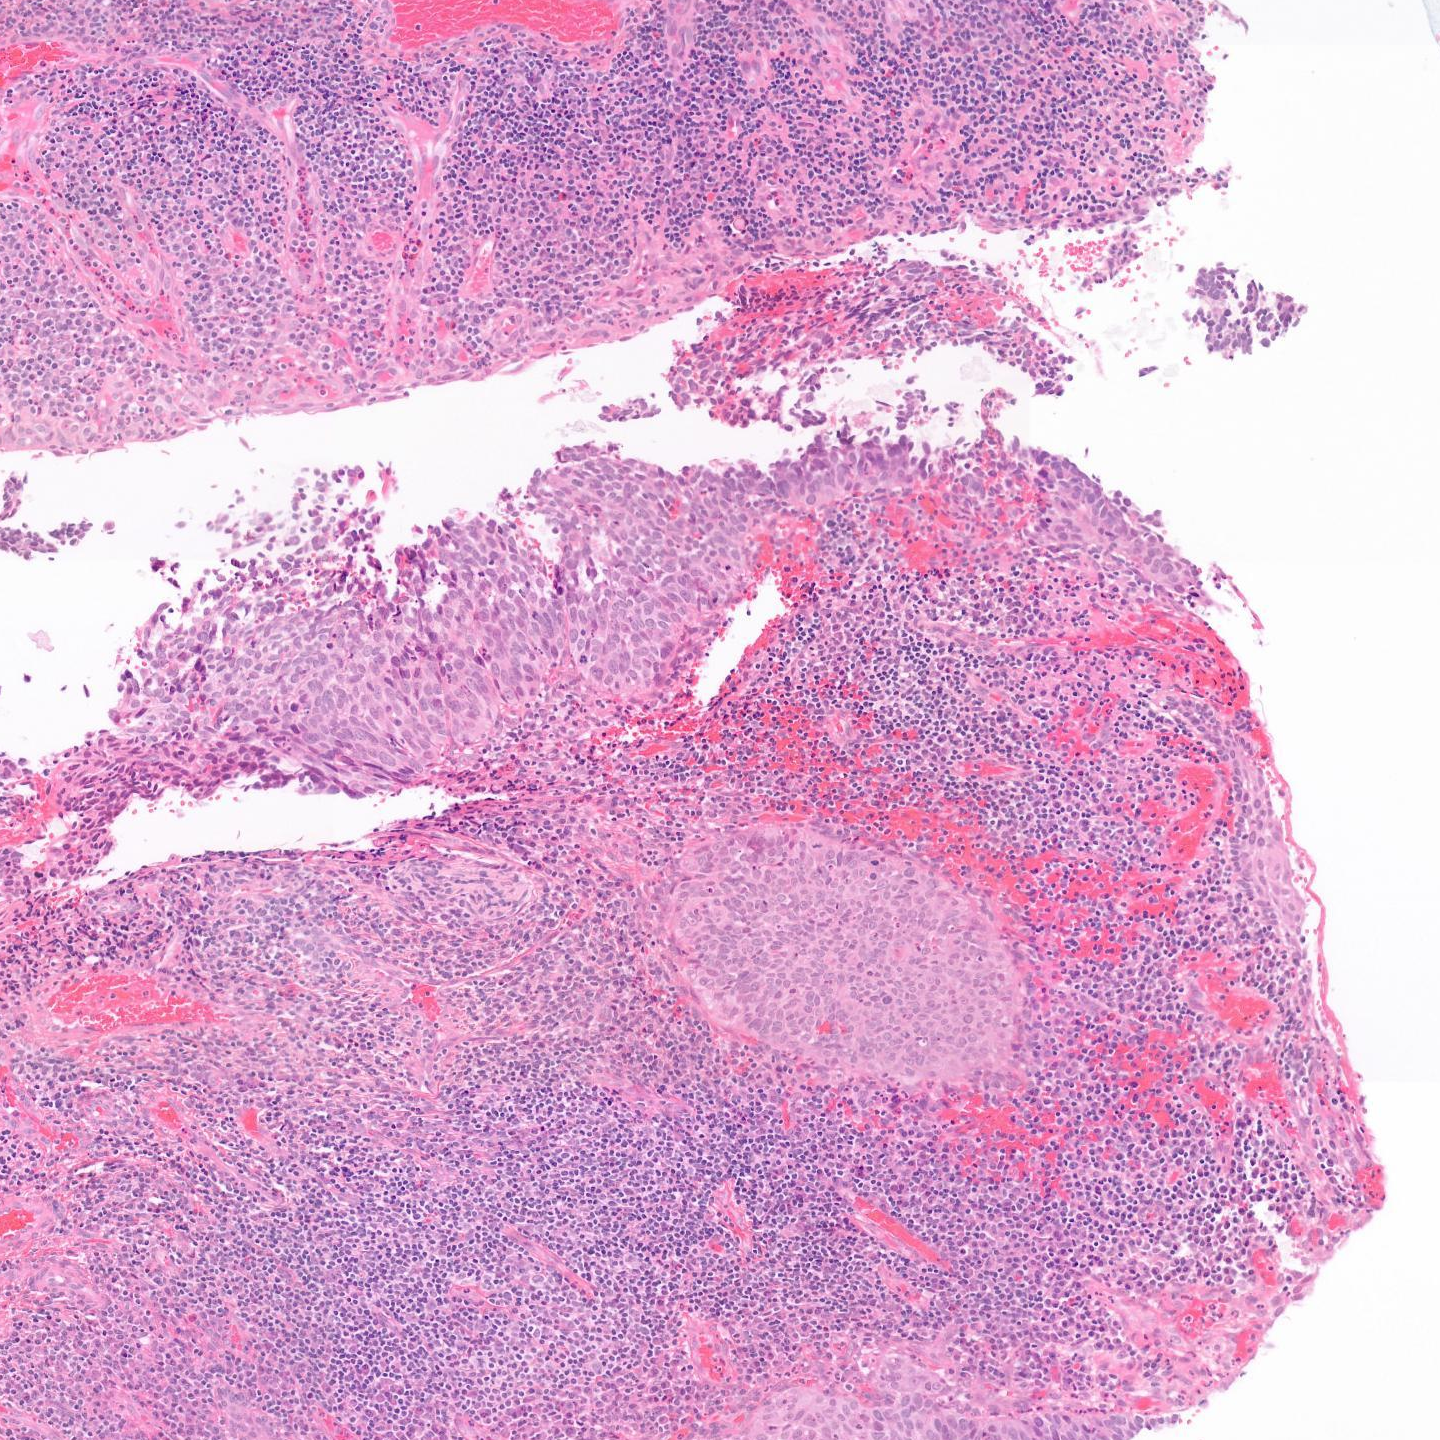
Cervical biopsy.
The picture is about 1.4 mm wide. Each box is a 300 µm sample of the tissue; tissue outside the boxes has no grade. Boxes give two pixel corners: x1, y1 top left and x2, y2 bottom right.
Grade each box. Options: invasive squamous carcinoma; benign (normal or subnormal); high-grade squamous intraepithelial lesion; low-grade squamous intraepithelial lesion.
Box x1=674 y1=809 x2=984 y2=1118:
Invasive squamous carcinoma.